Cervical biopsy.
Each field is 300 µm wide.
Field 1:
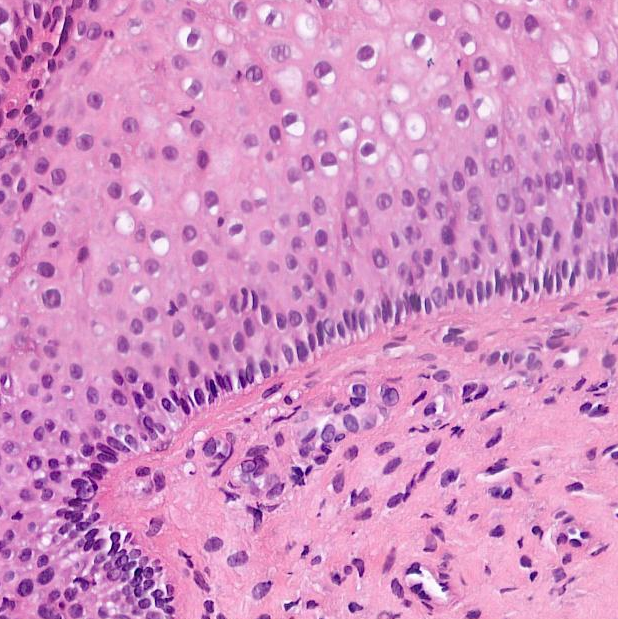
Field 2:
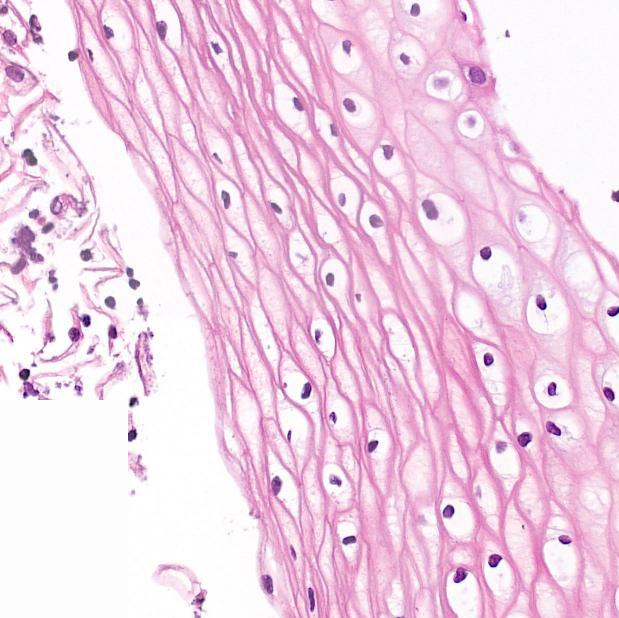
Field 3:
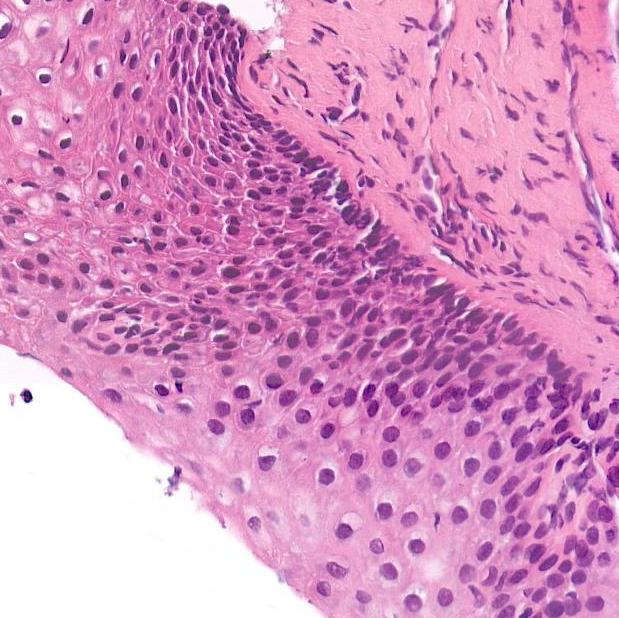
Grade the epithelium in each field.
Field 1: benign (normal or subnormal).
Field 2: benign (normal or subnormal).
Field 3: benign (normal or subnormal).